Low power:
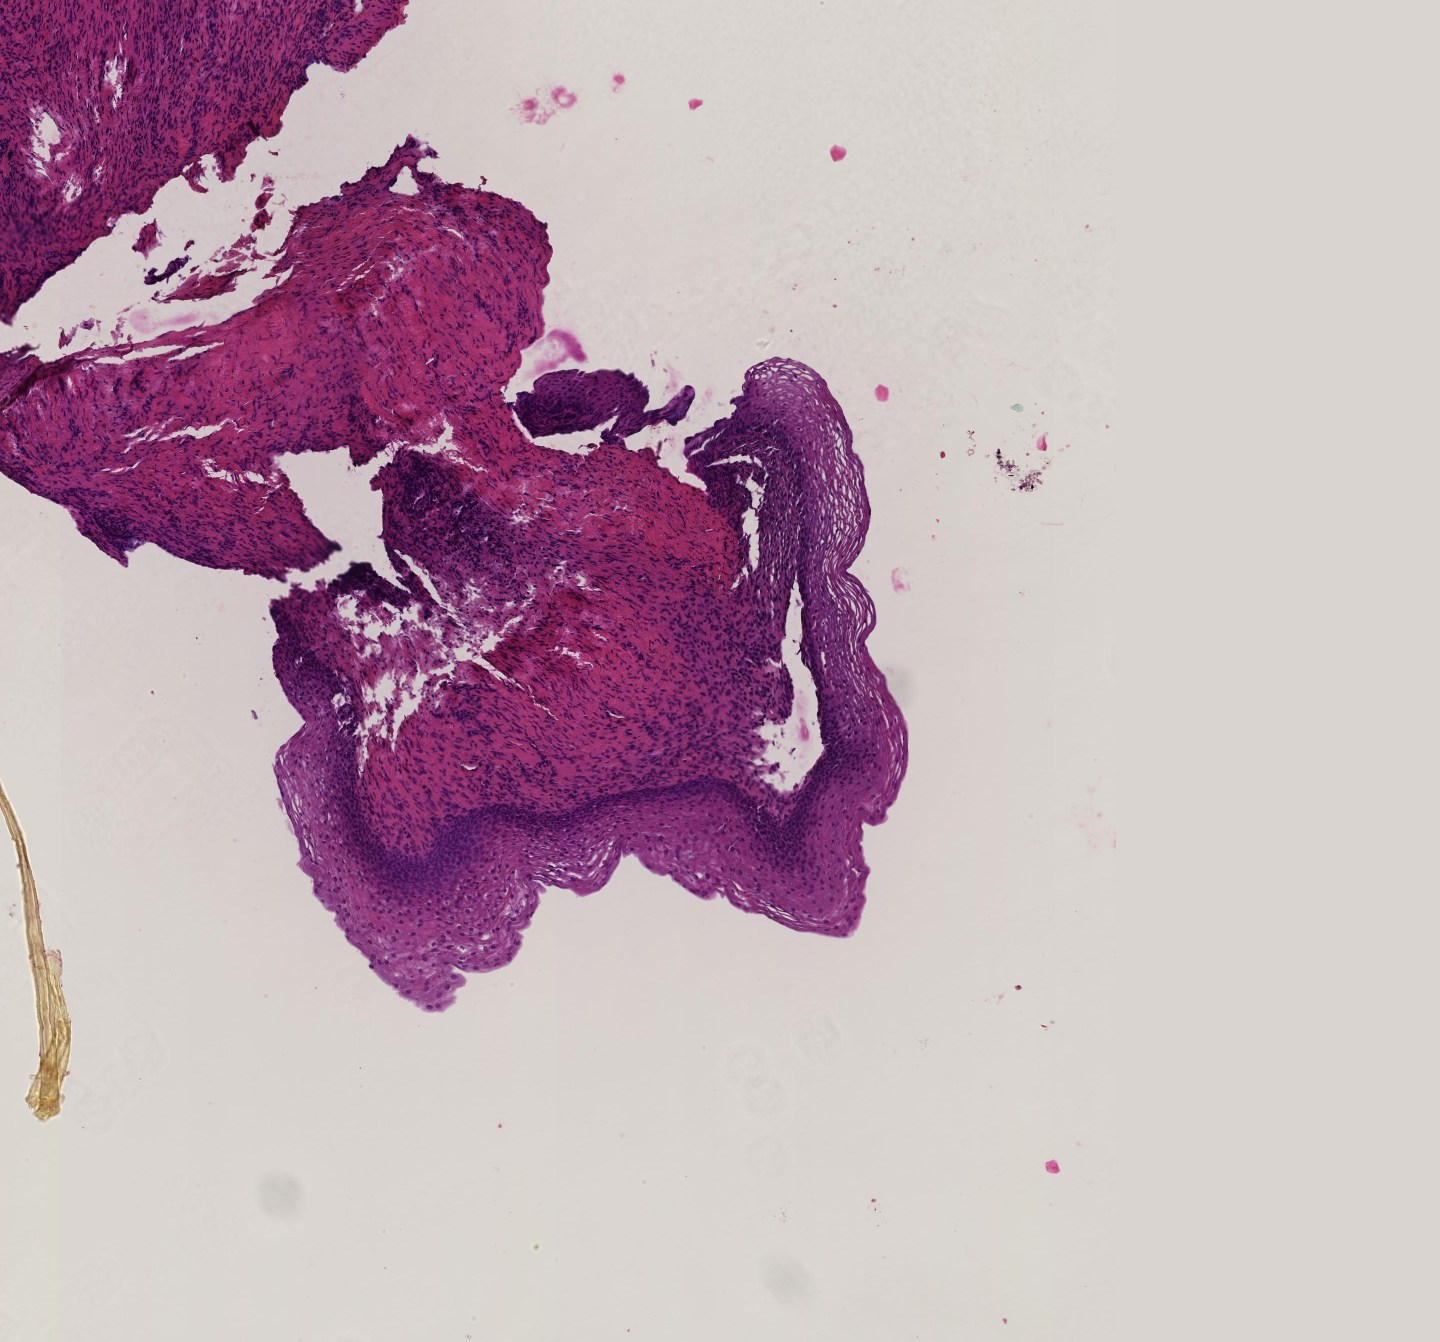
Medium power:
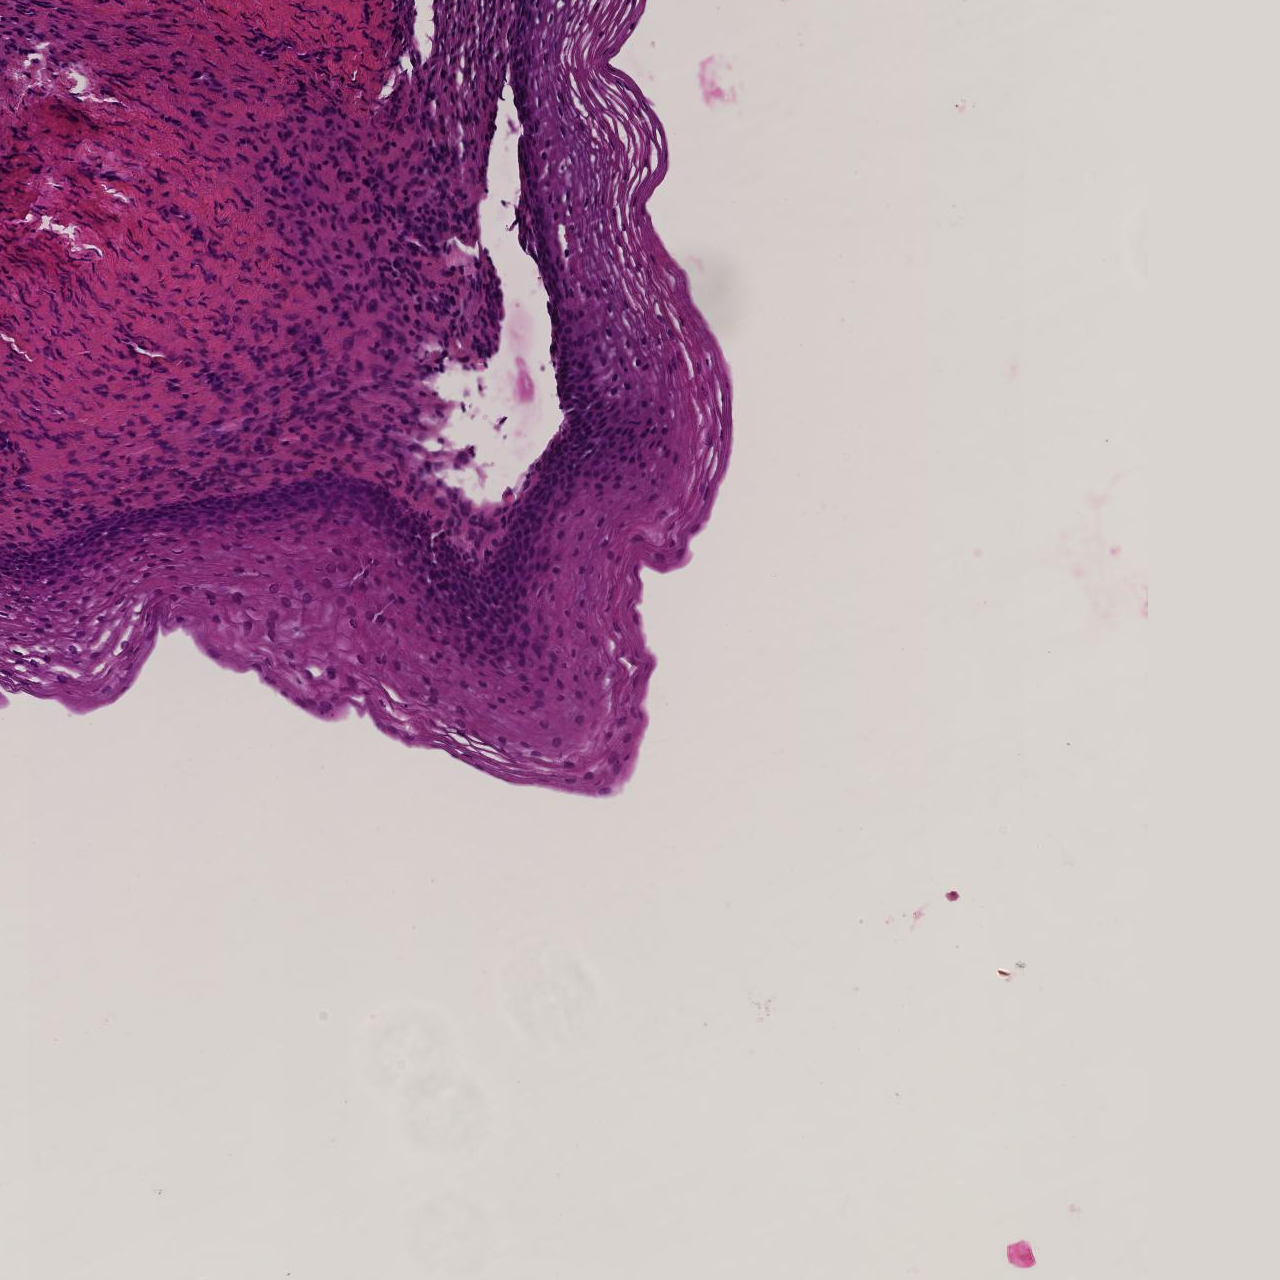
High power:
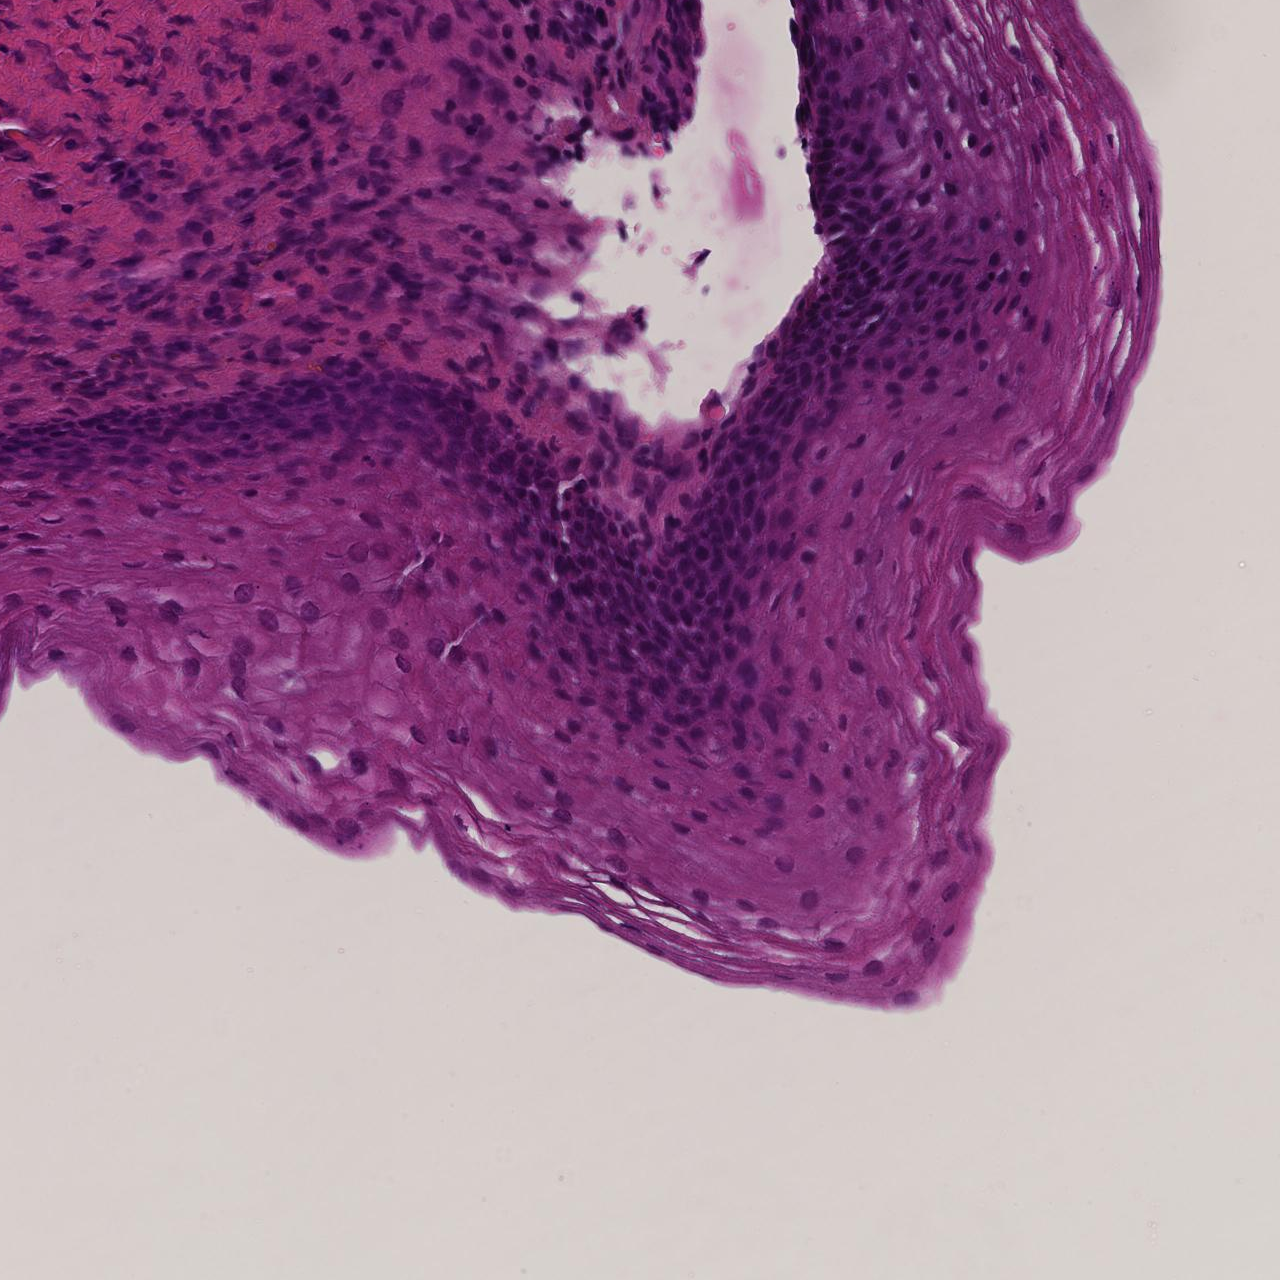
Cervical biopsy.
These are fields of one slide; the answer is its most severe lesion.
Slide grade: low-grade squamous intraepithelial lesion.